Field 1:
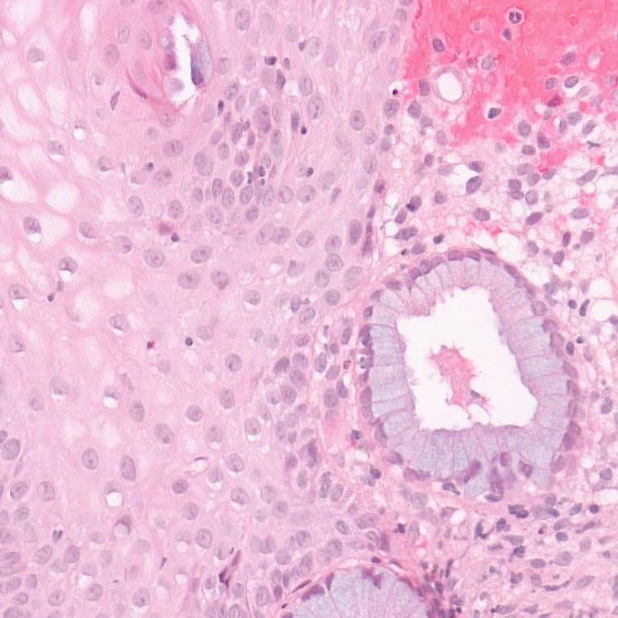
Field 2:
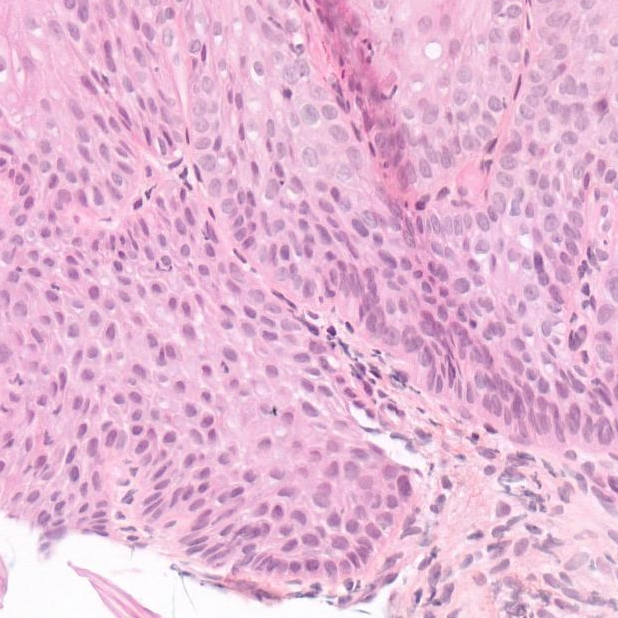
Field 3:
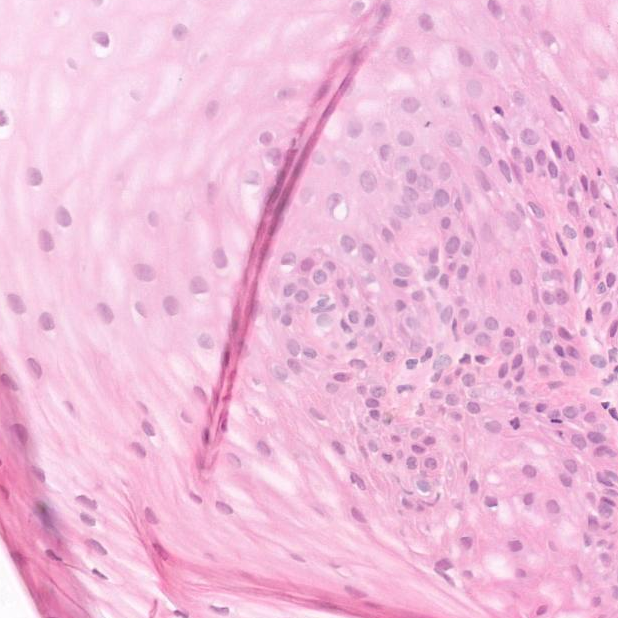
Cervical biopsy.
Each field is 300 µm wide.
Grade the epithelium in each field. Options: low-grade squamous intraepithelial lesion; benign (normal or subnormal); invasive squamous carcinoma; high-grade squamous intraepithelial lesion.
Field 1: benign (normal or subnormal).
Field 2: benign (normal or subnormal).
Field 3: benign (normal or subnormal).